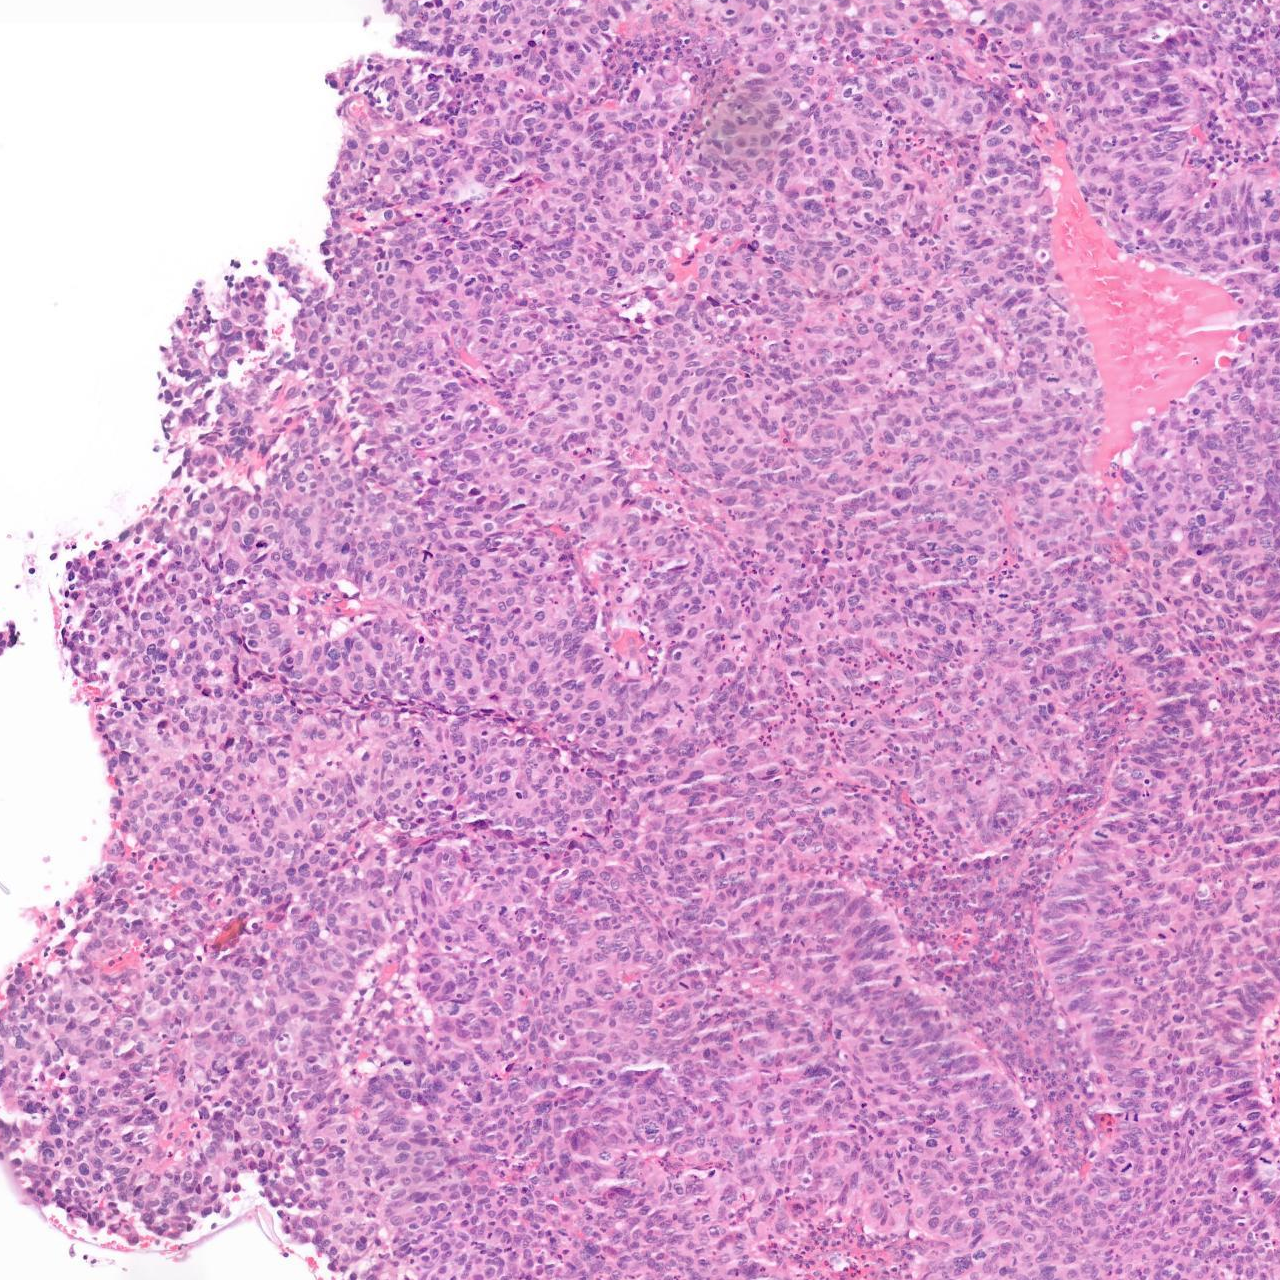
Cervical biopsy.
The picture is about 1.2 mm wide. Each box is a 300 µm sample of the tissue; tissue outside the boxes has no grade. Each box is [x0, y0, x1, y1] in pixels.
Invasive cancer (squamous carcinoma): [590, 92, 899, 402]; [603, 720, 912, 1029]